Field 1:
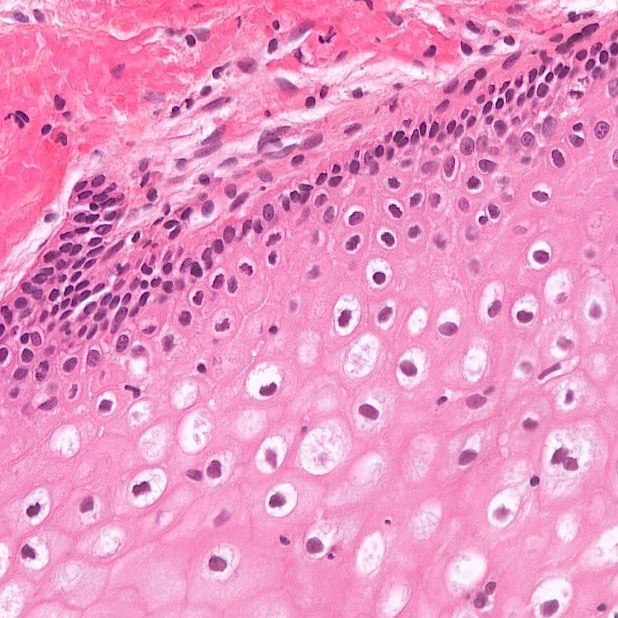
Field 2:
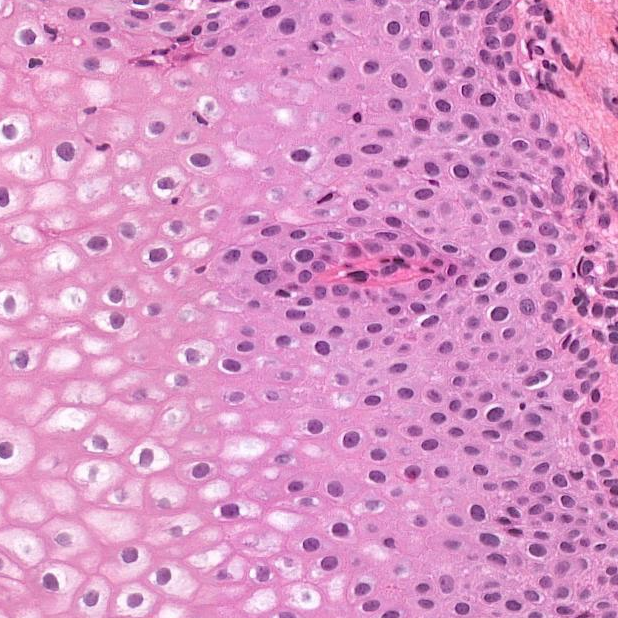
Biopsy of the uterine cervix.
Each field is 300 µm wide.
Field 1: benign (normal or subnormal).
Field 2: benign (normal or subnormal).